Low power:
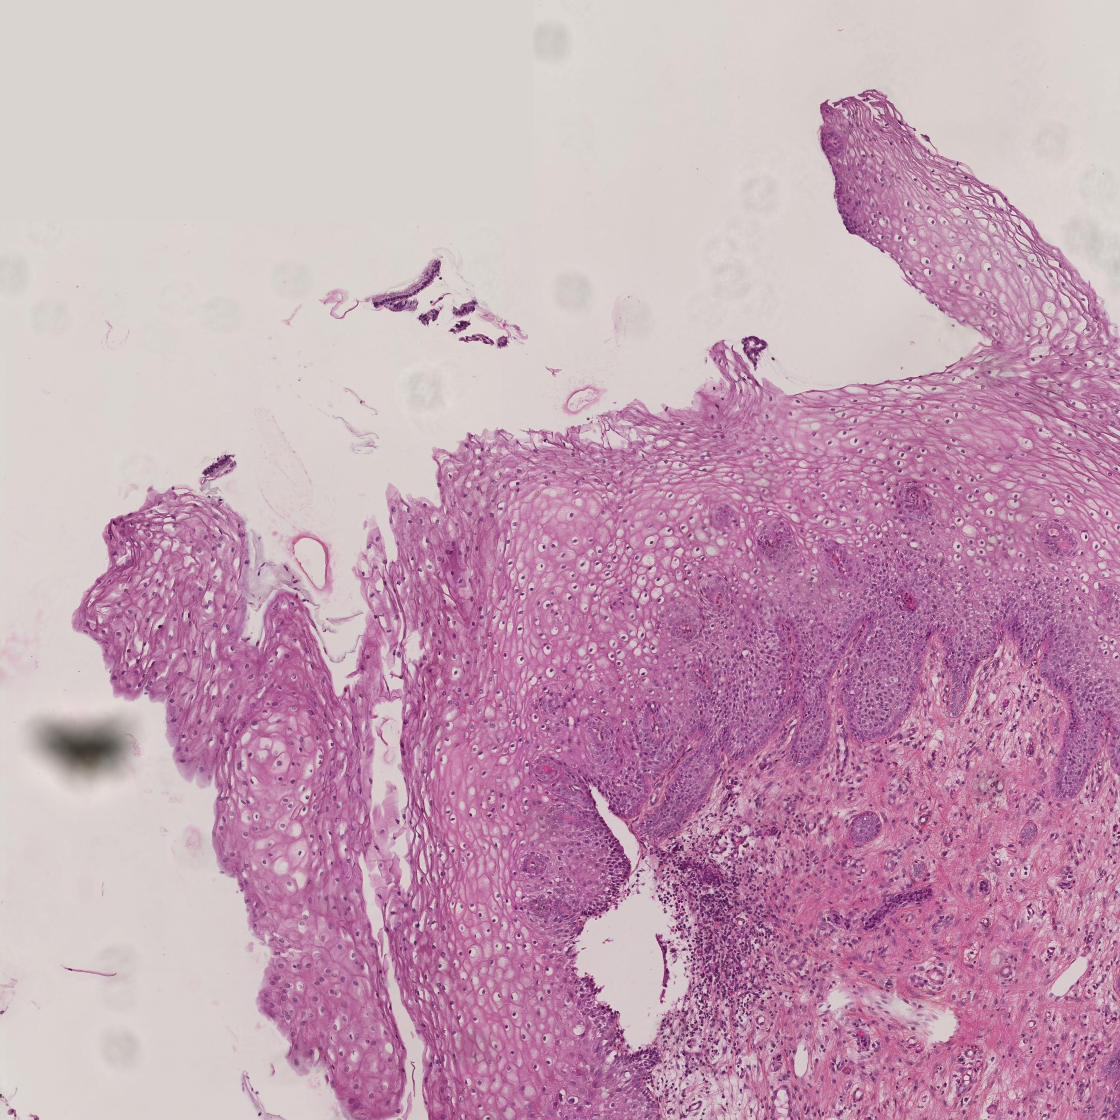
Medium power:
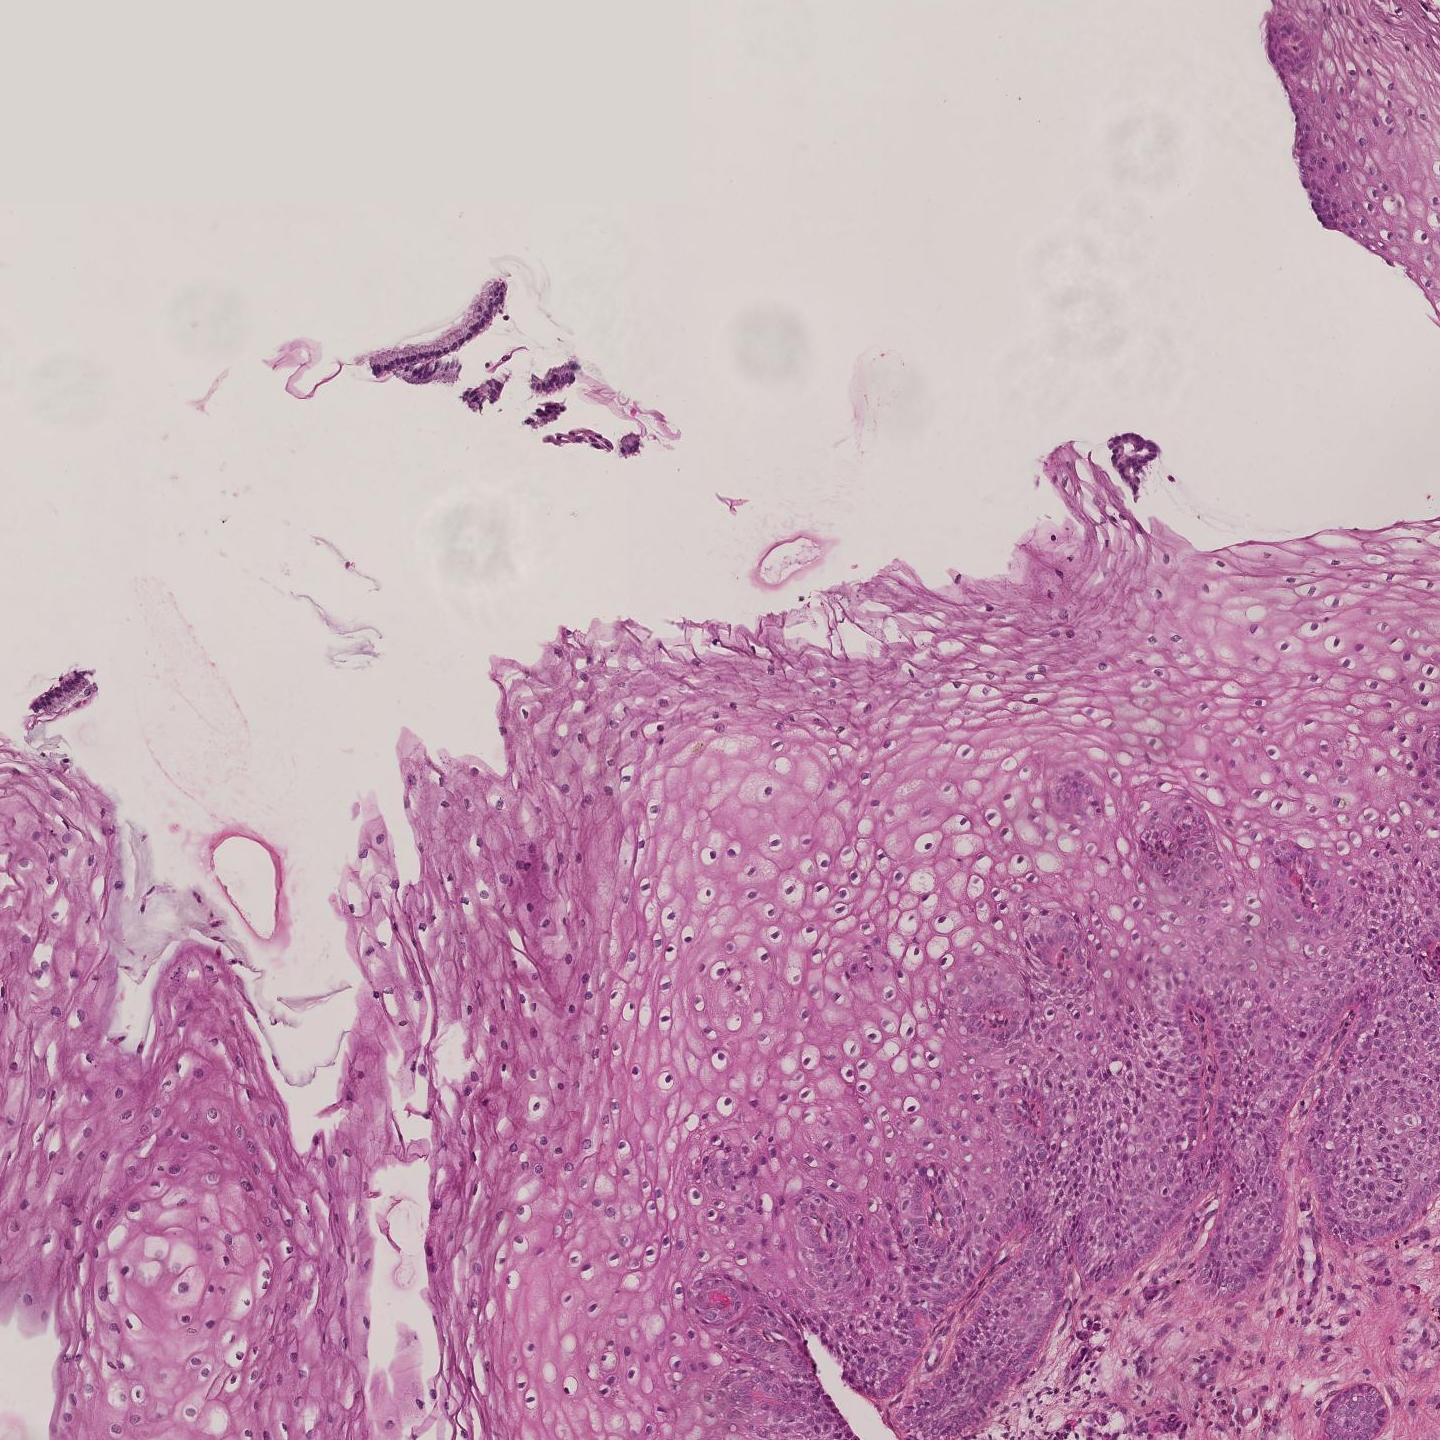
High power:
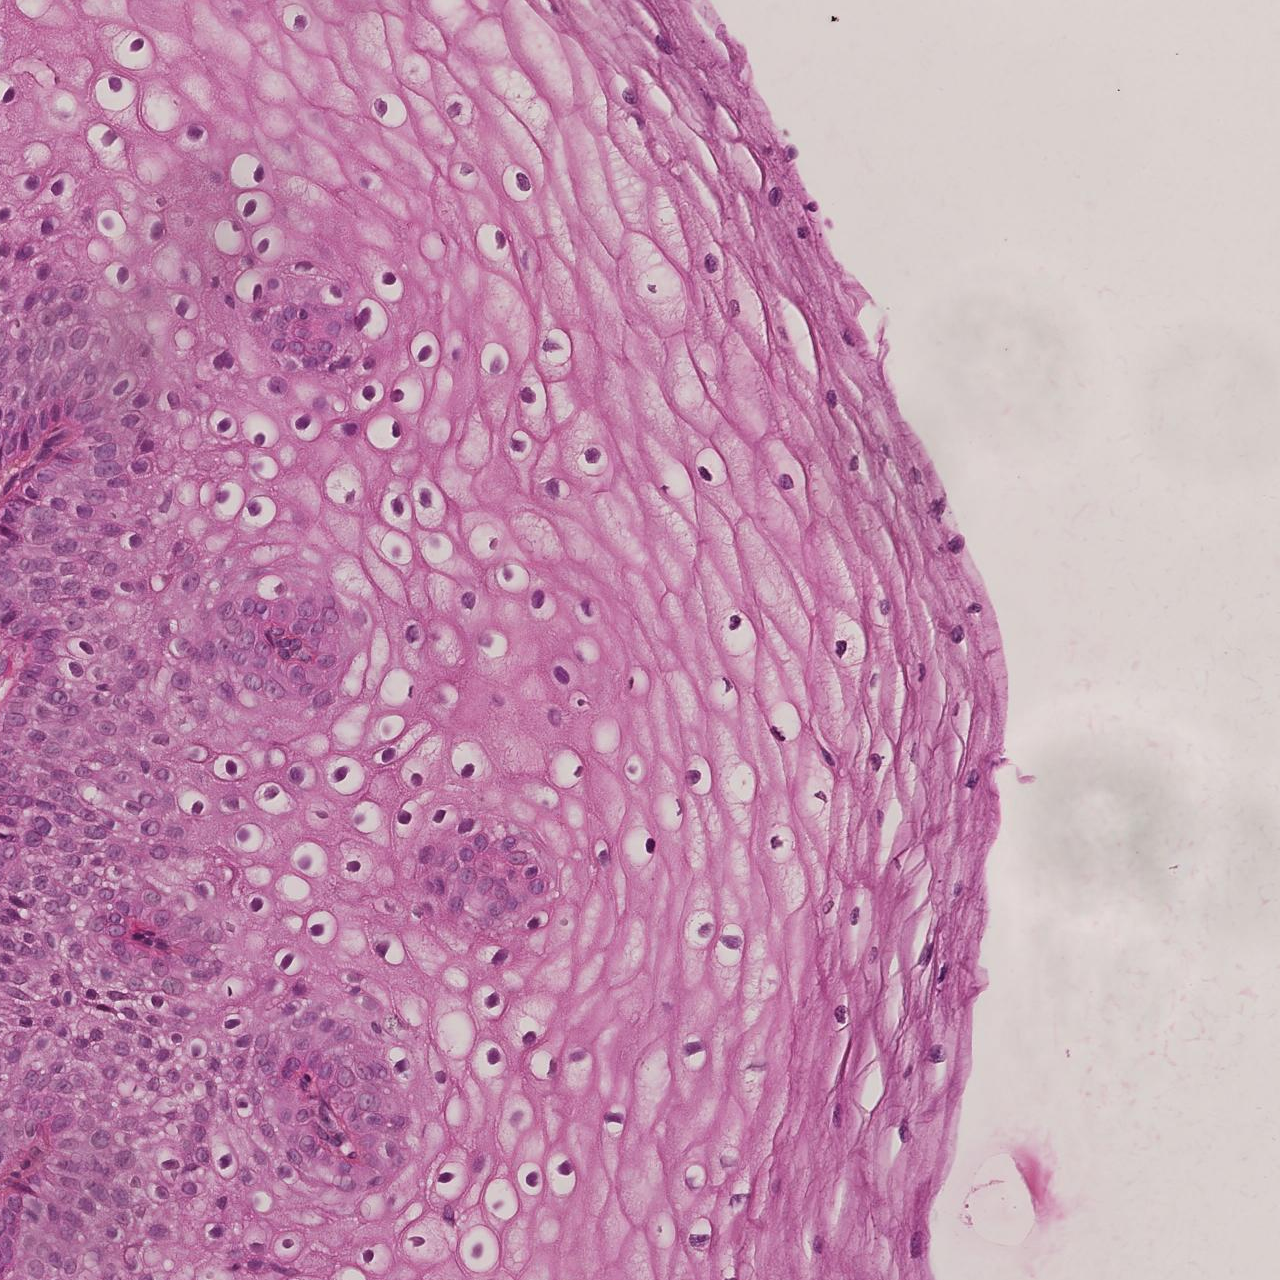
Biopsy of the uterine cervix.
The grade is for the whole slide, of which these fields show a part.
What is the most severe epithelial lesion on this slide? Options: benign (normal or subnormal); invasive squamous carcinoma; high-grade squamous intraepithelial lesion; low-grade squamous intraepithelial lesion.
Benign (normal or subnormal).